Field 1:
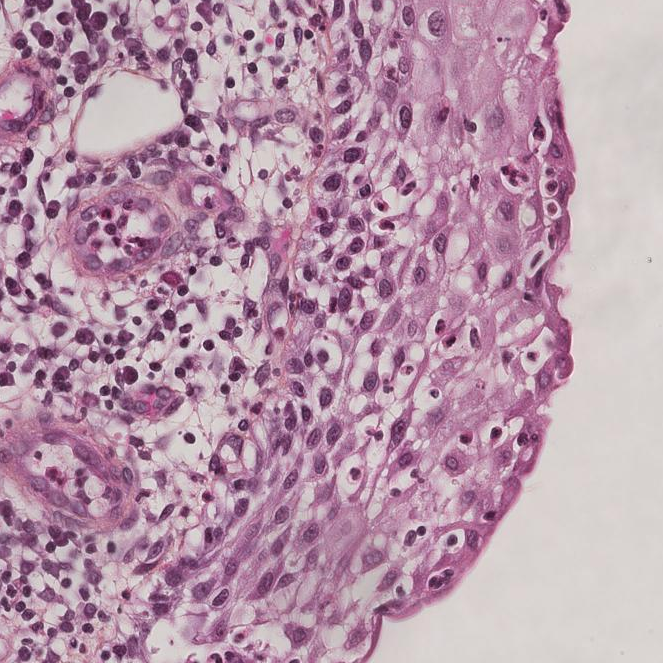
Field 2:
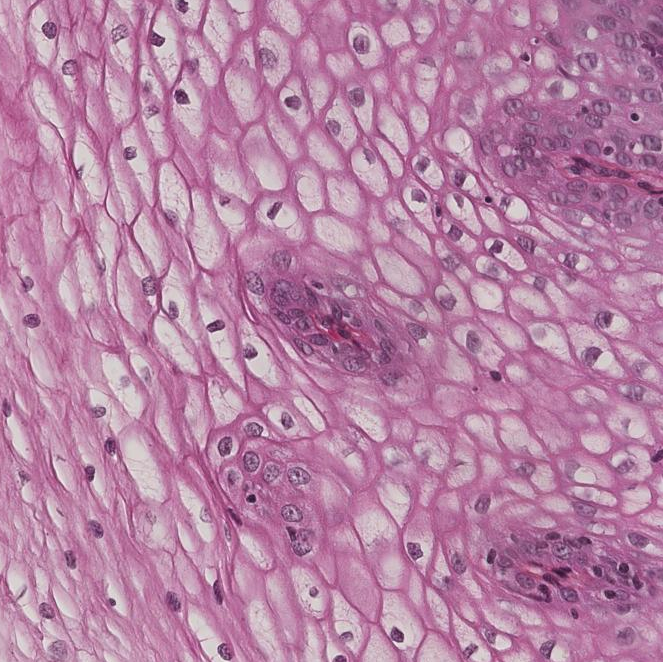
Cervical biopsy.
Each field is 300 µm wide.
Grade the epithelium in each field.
Field 1: benign (normal or subnormal).
Field 2: benign (normal or subnormal).